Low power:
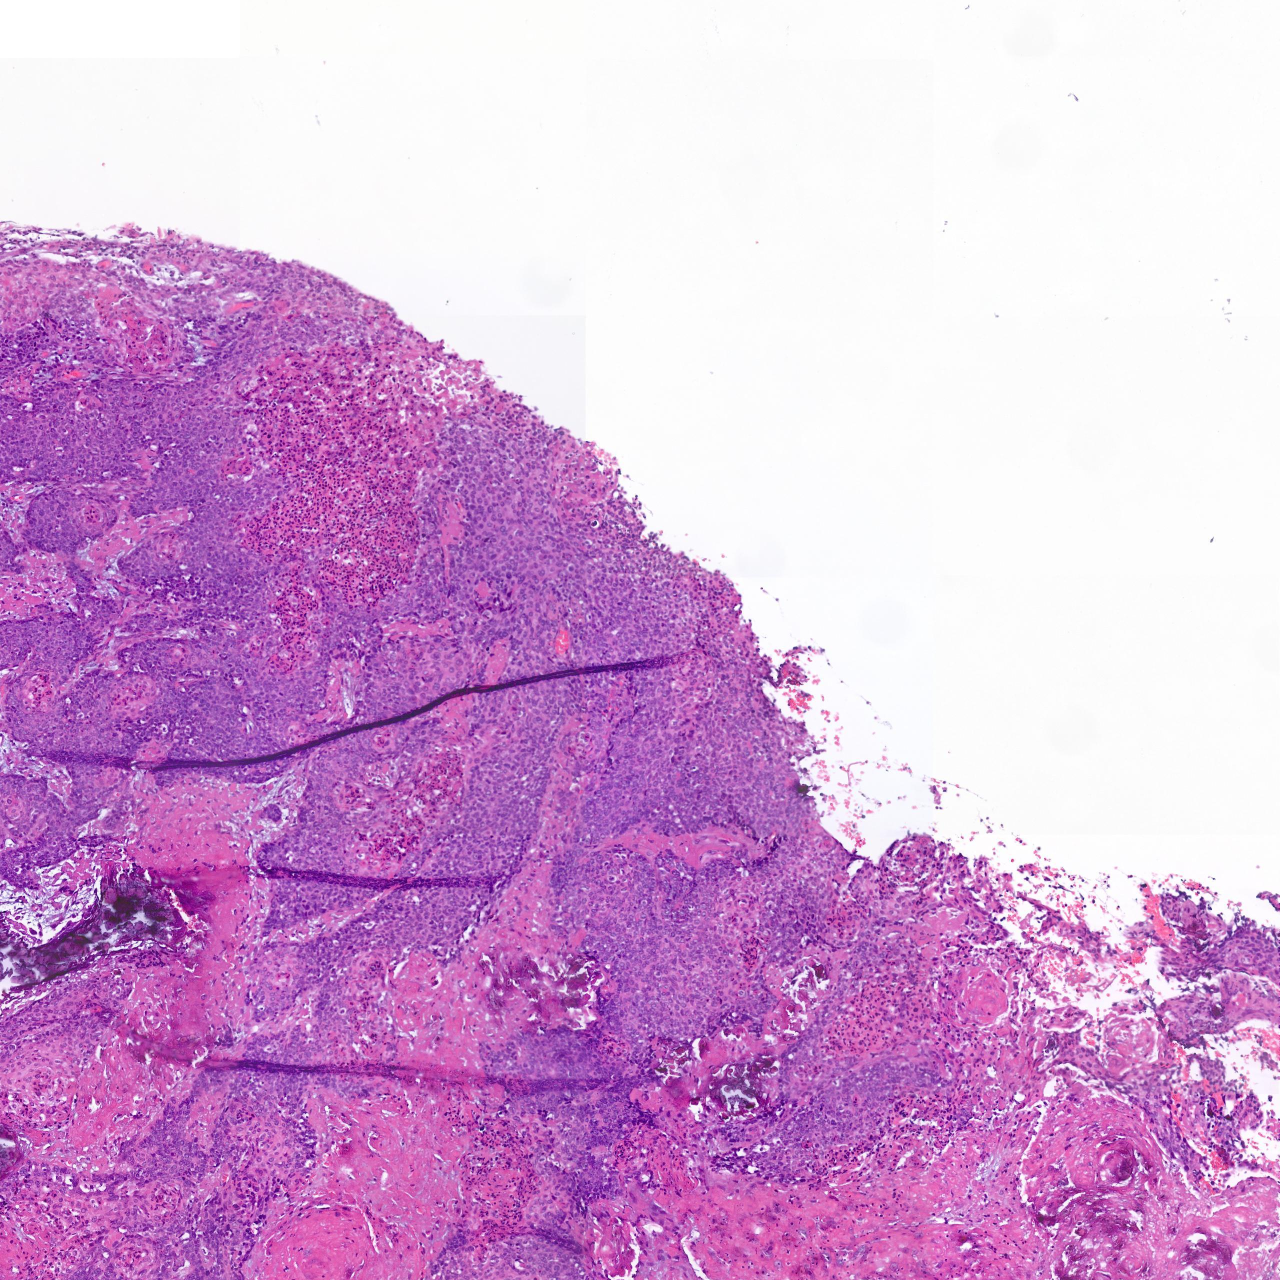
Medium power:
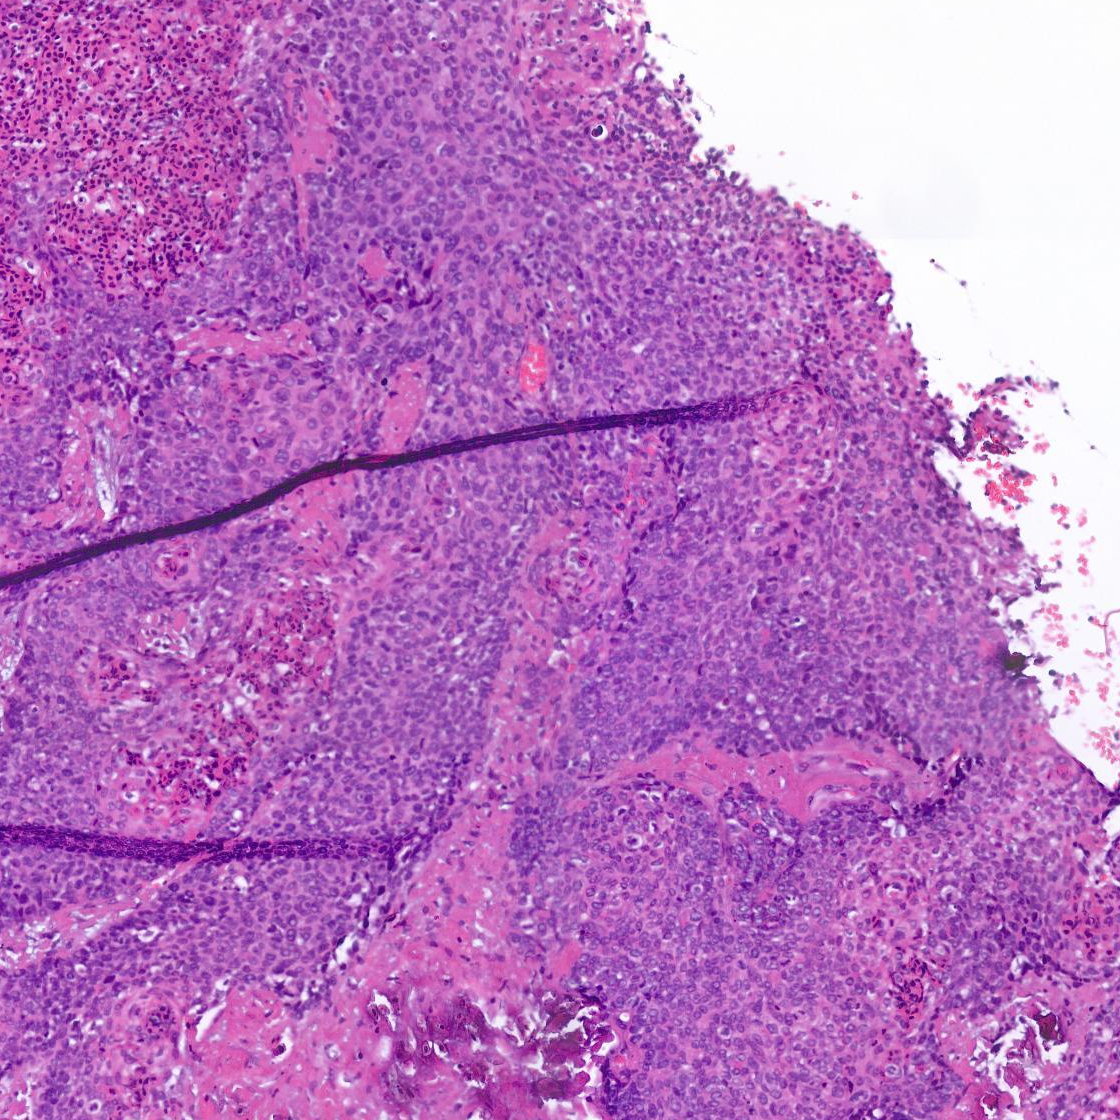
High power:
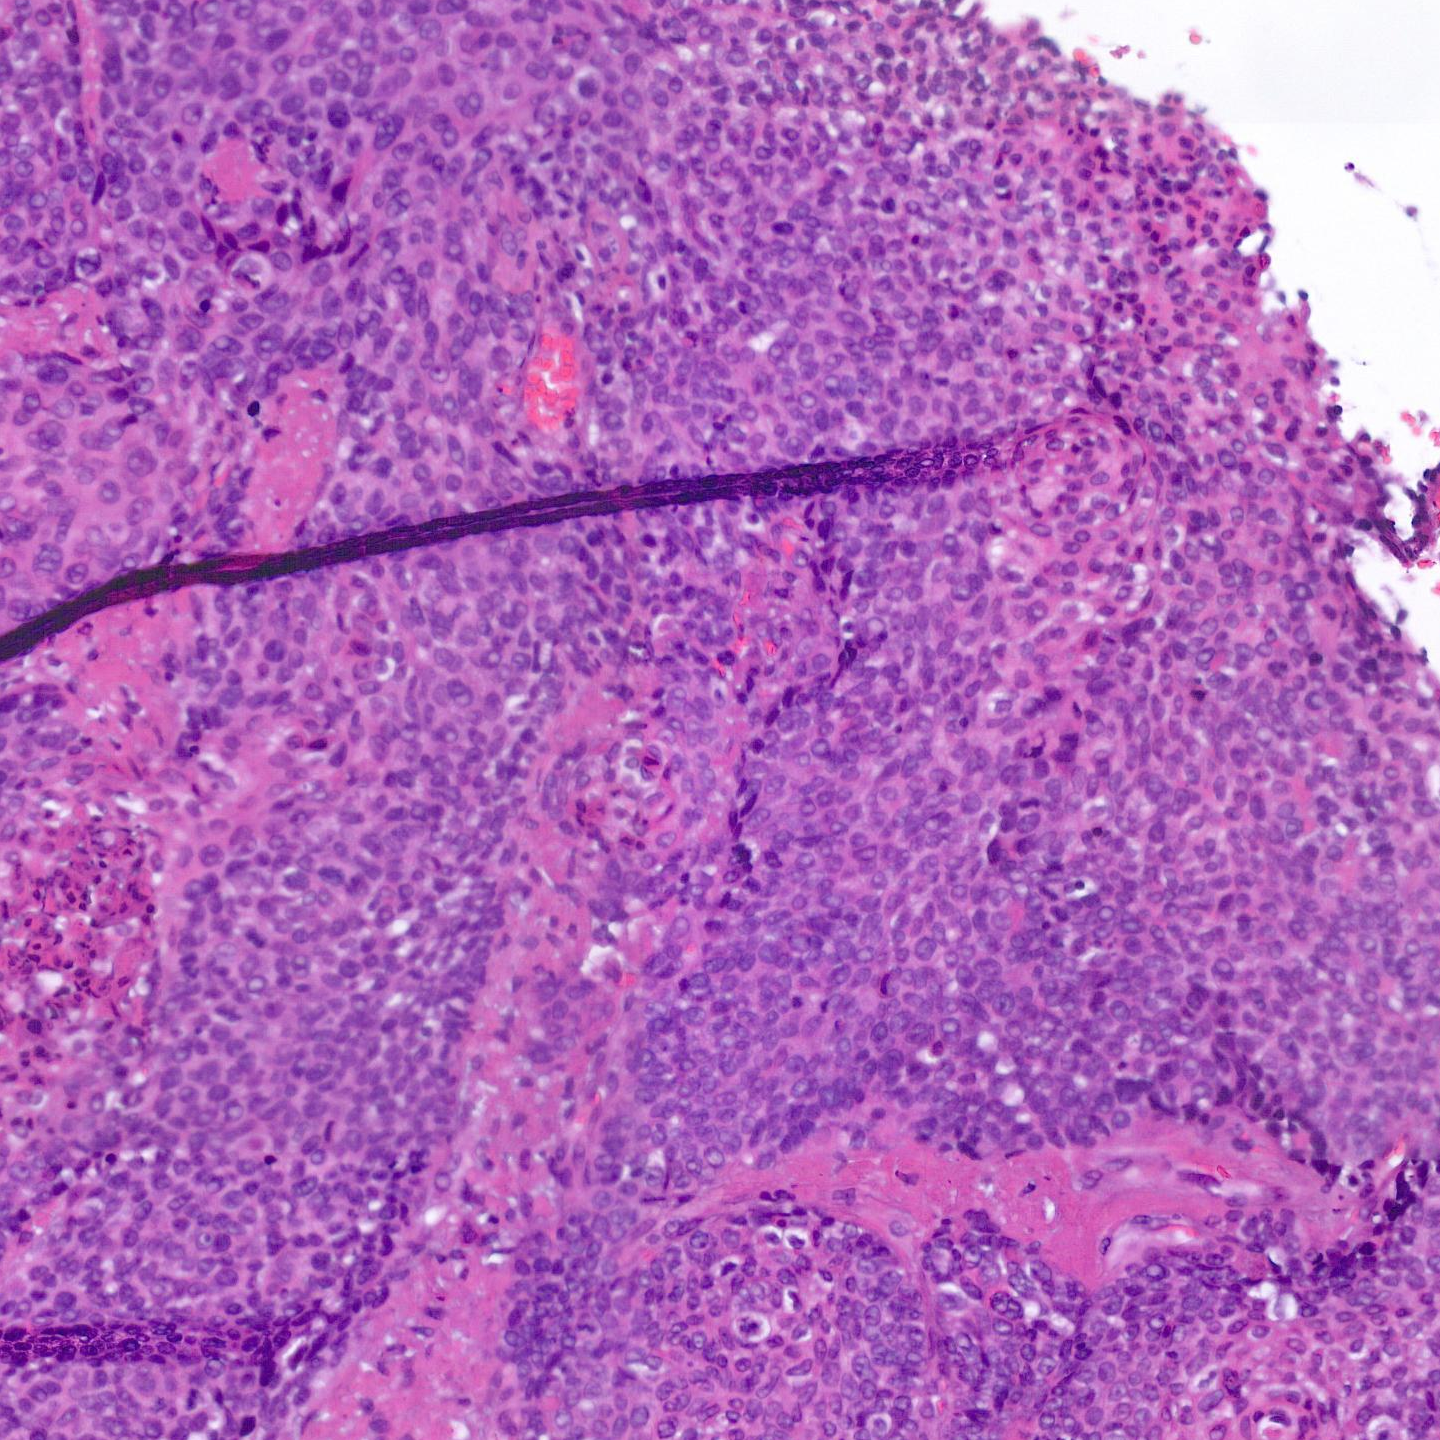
Biopsy of the uterine cervix.
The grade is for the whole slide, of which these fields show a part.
Invasive squamous carcinoma.